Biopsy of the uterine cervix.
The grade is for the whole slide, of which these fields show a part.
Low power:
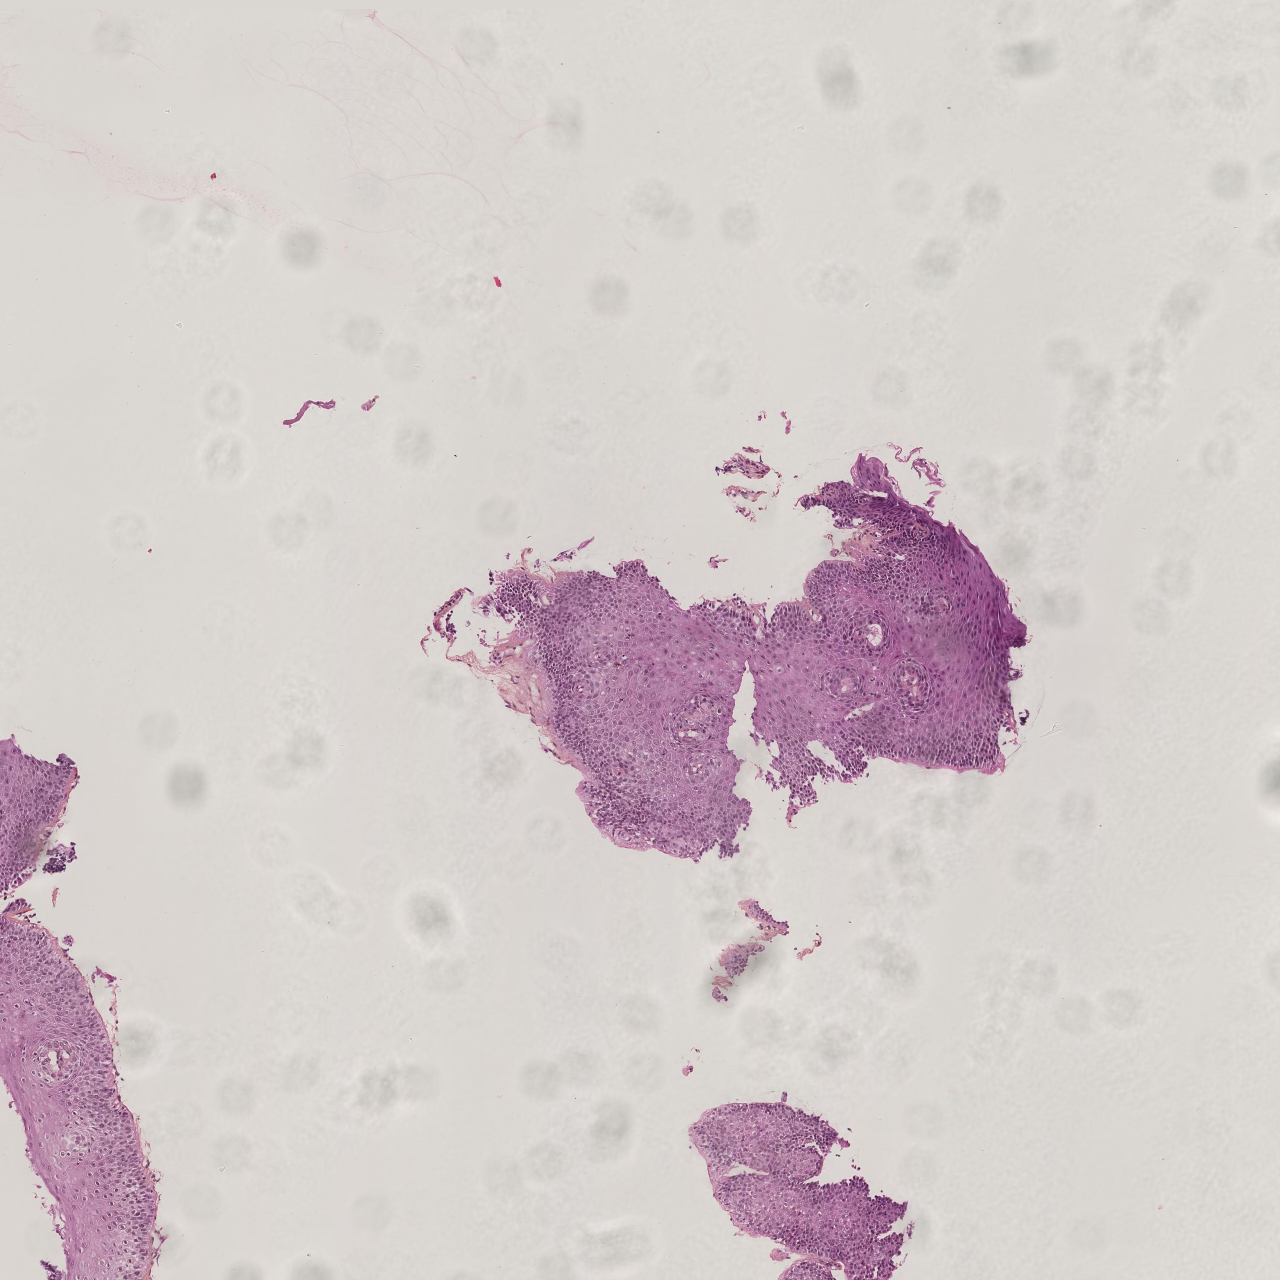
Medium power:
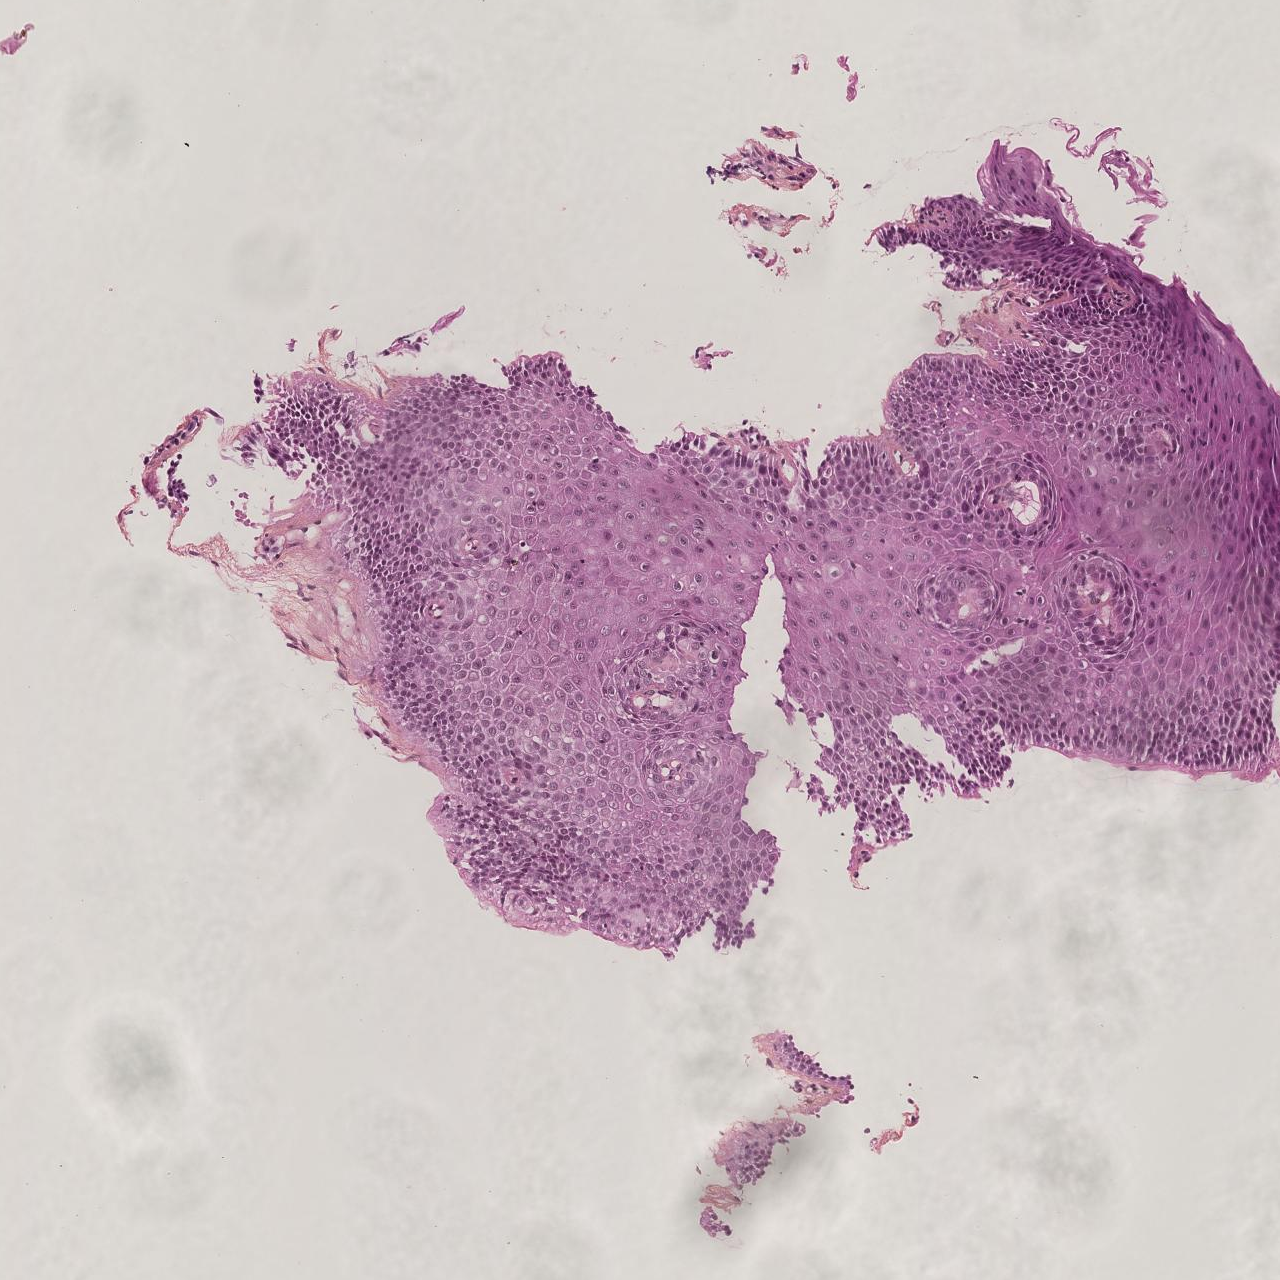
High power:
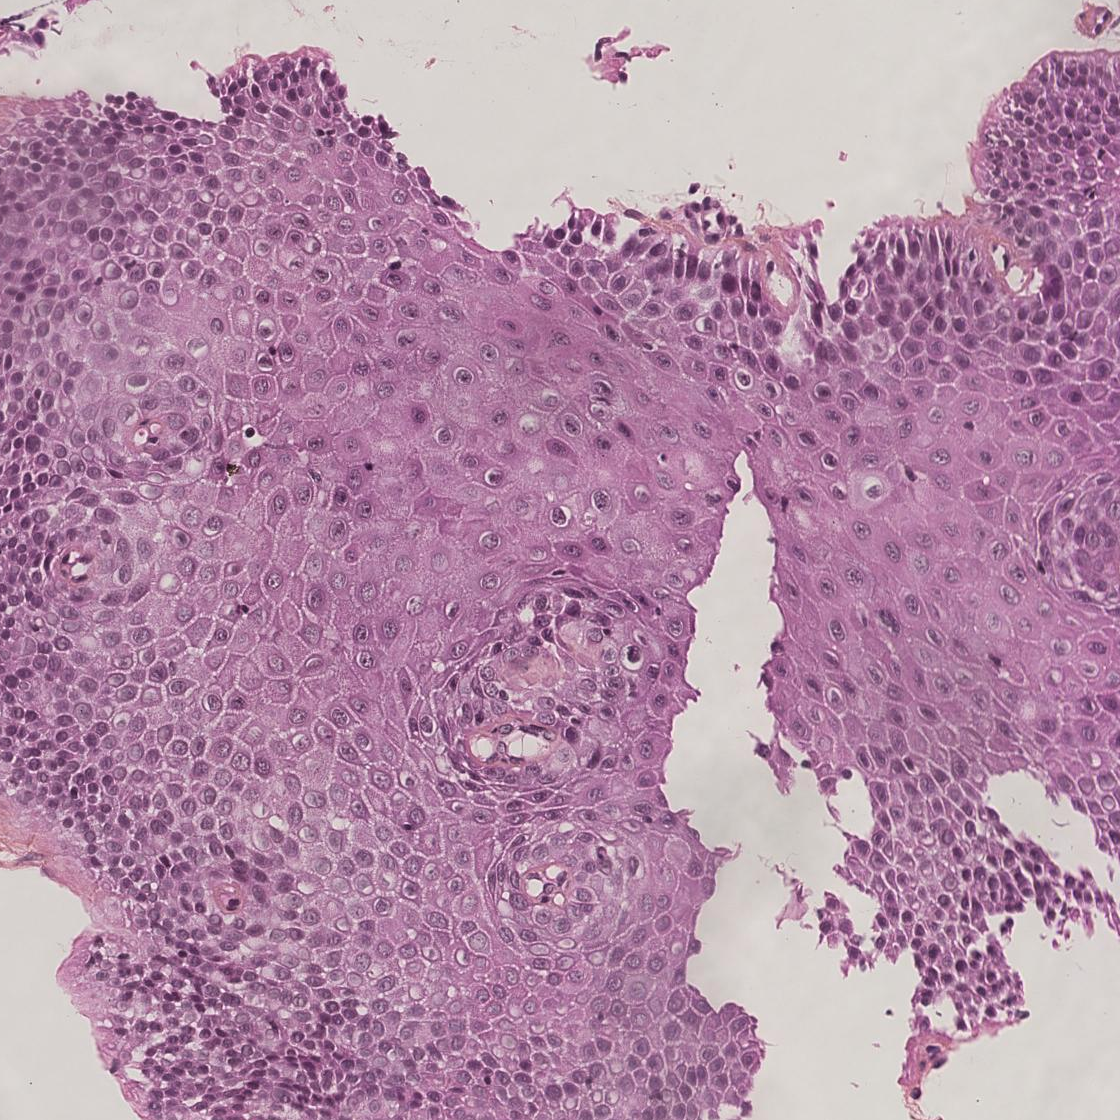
Most severe finding on the slide: LSIL (low-grade squamous intraepithelial lesion).